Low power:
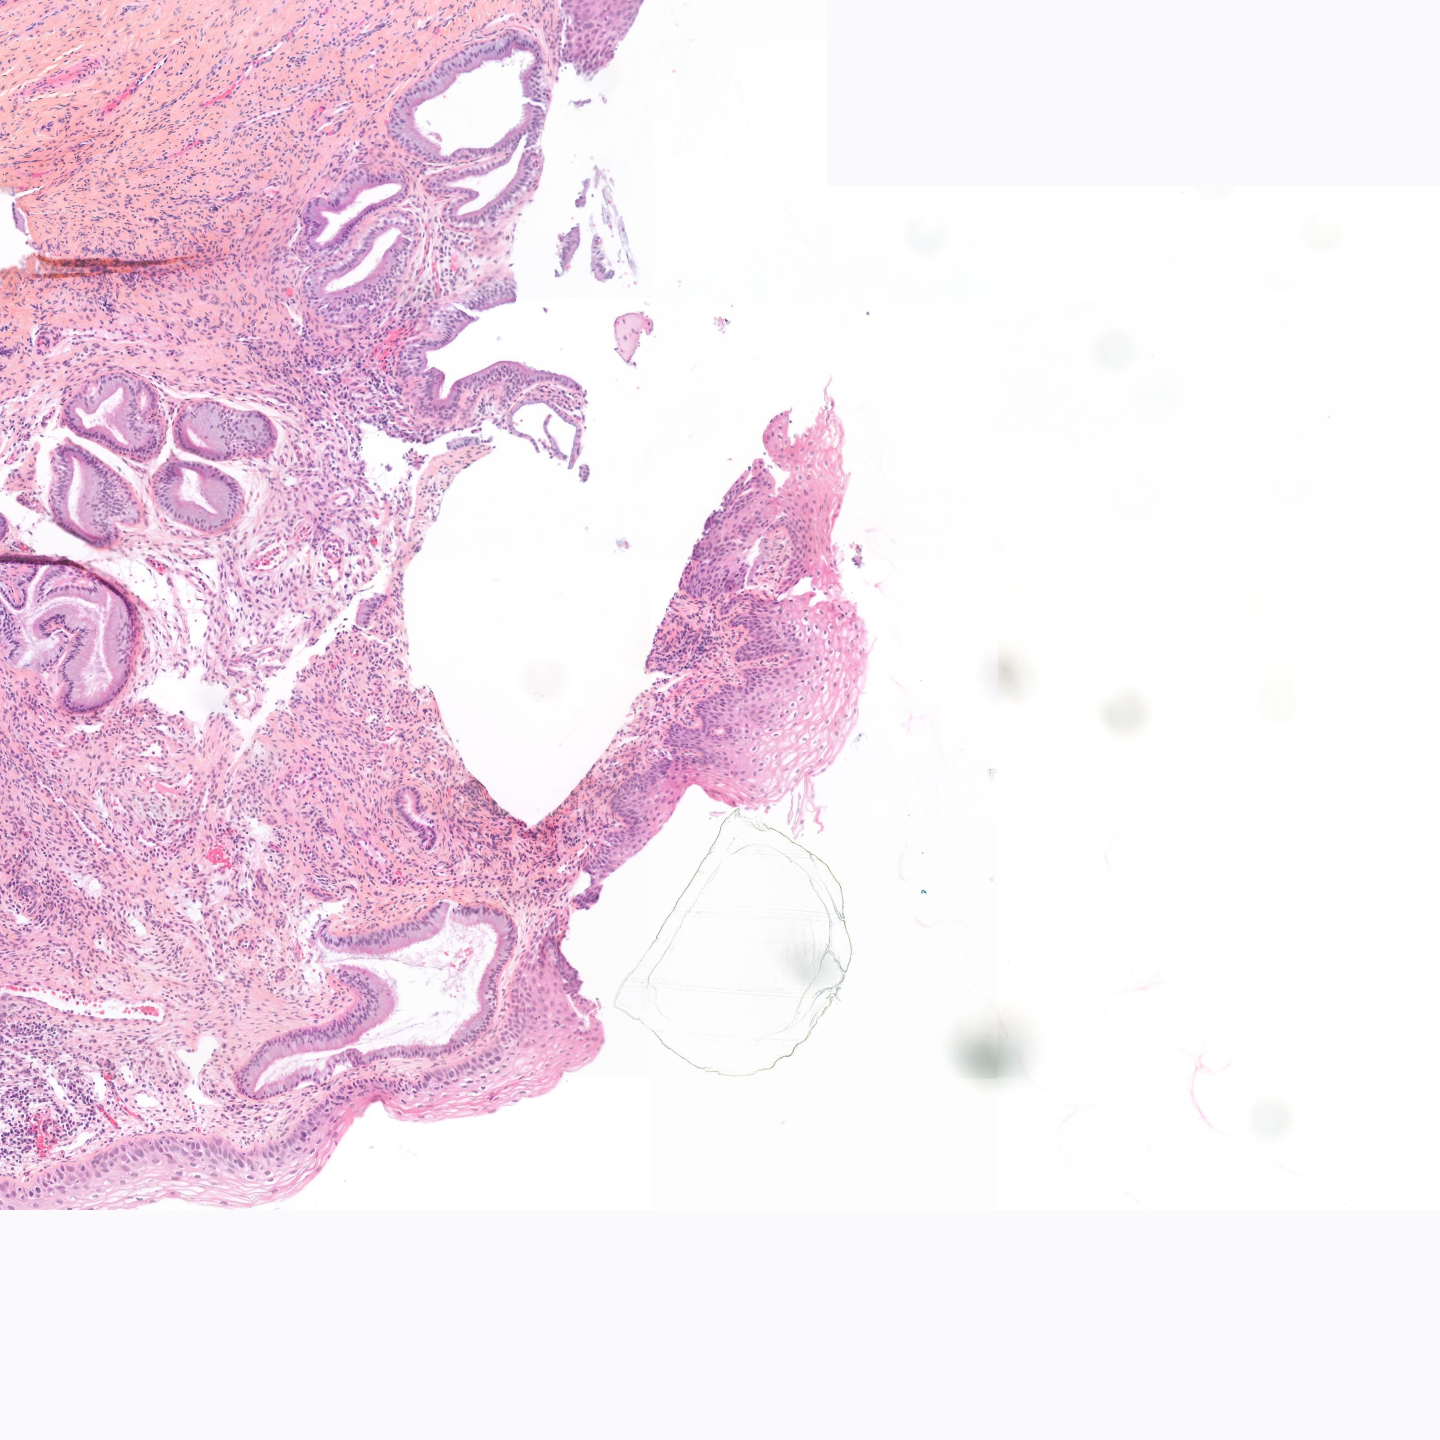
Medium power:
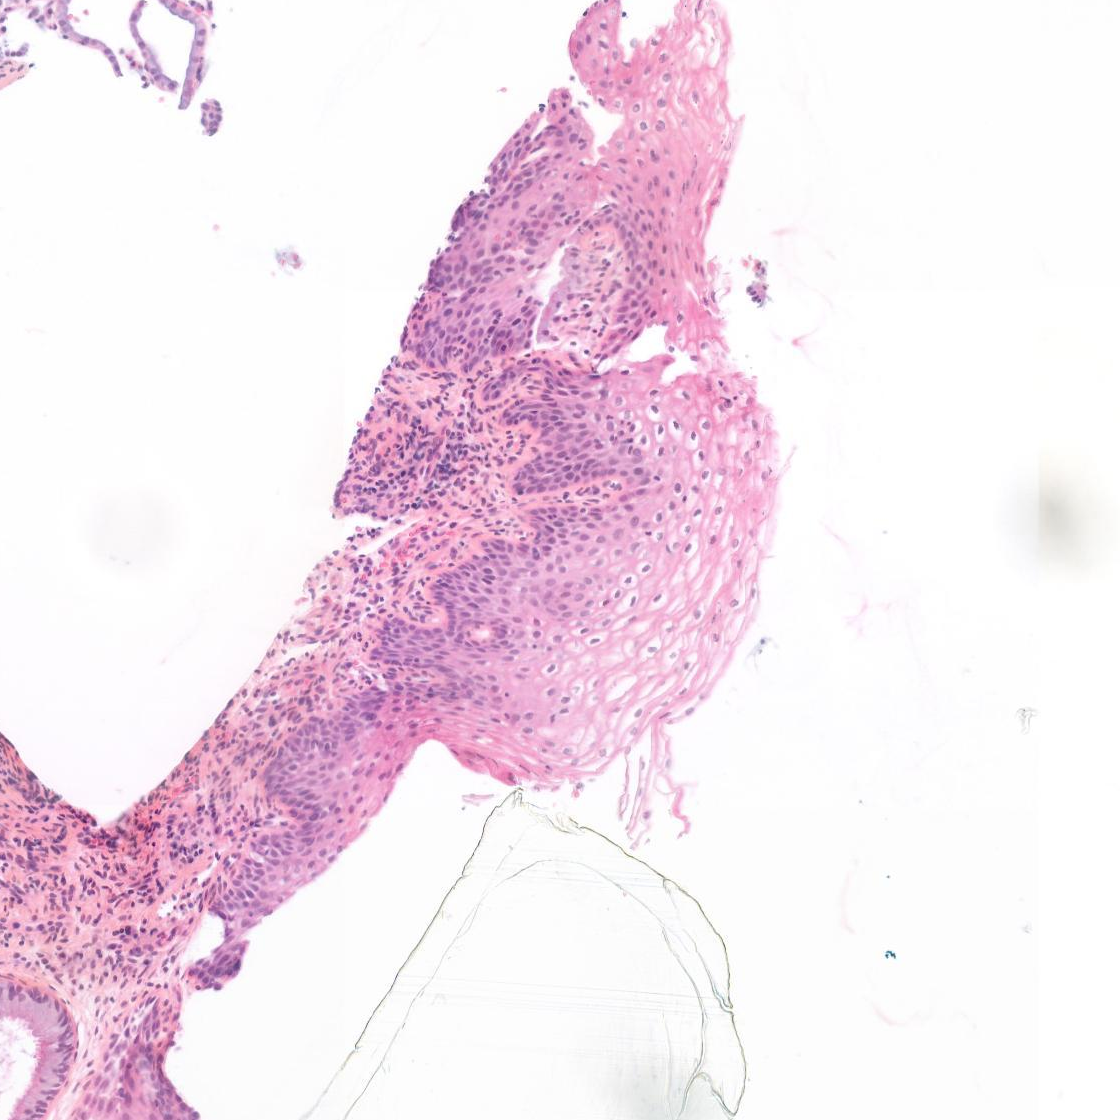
Cervical biopsy.
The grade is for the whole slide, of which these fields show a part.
Most severe finding on the slide: low-grade squamous intraepithelial lesion.